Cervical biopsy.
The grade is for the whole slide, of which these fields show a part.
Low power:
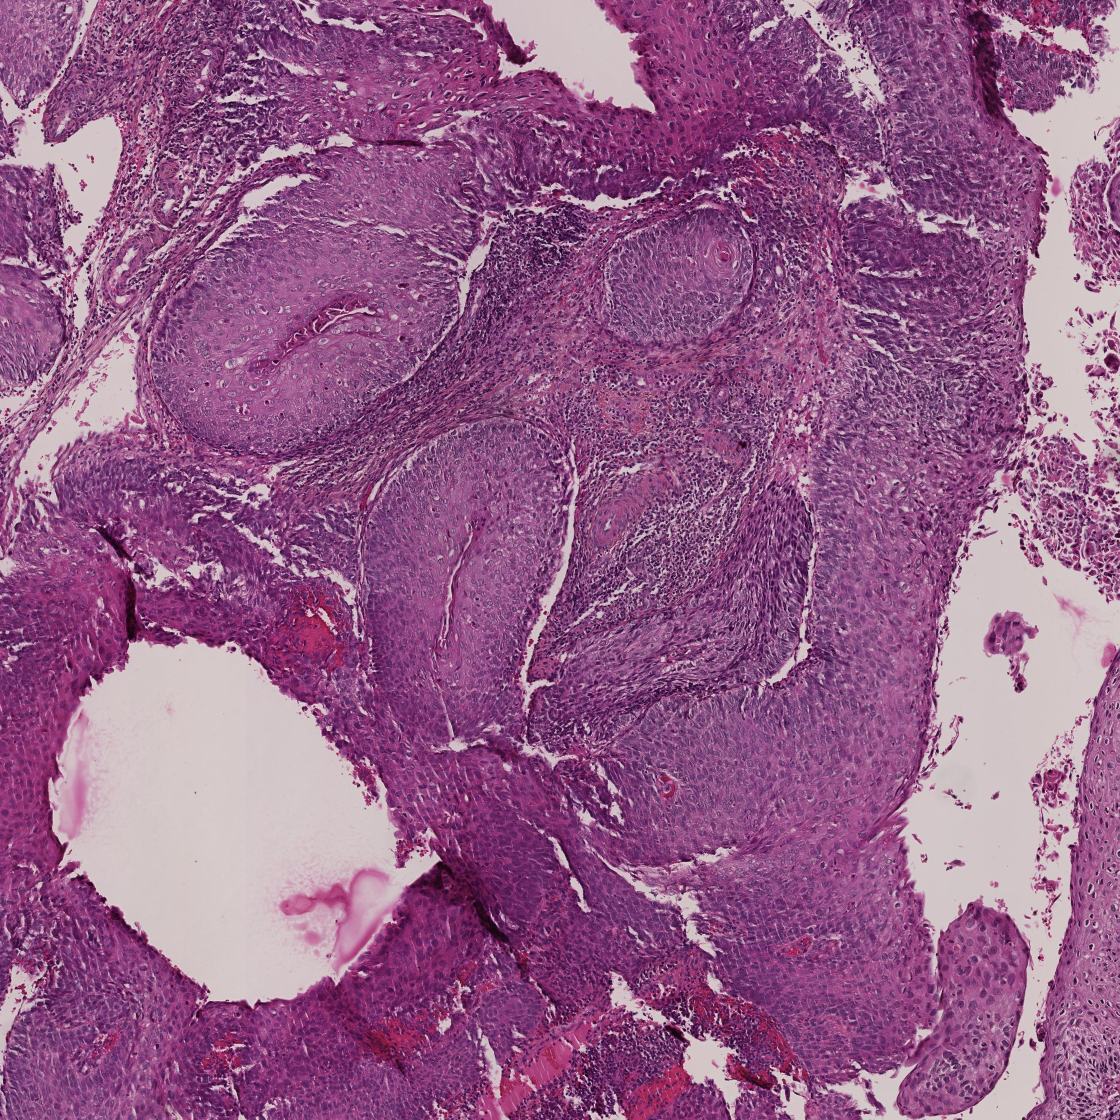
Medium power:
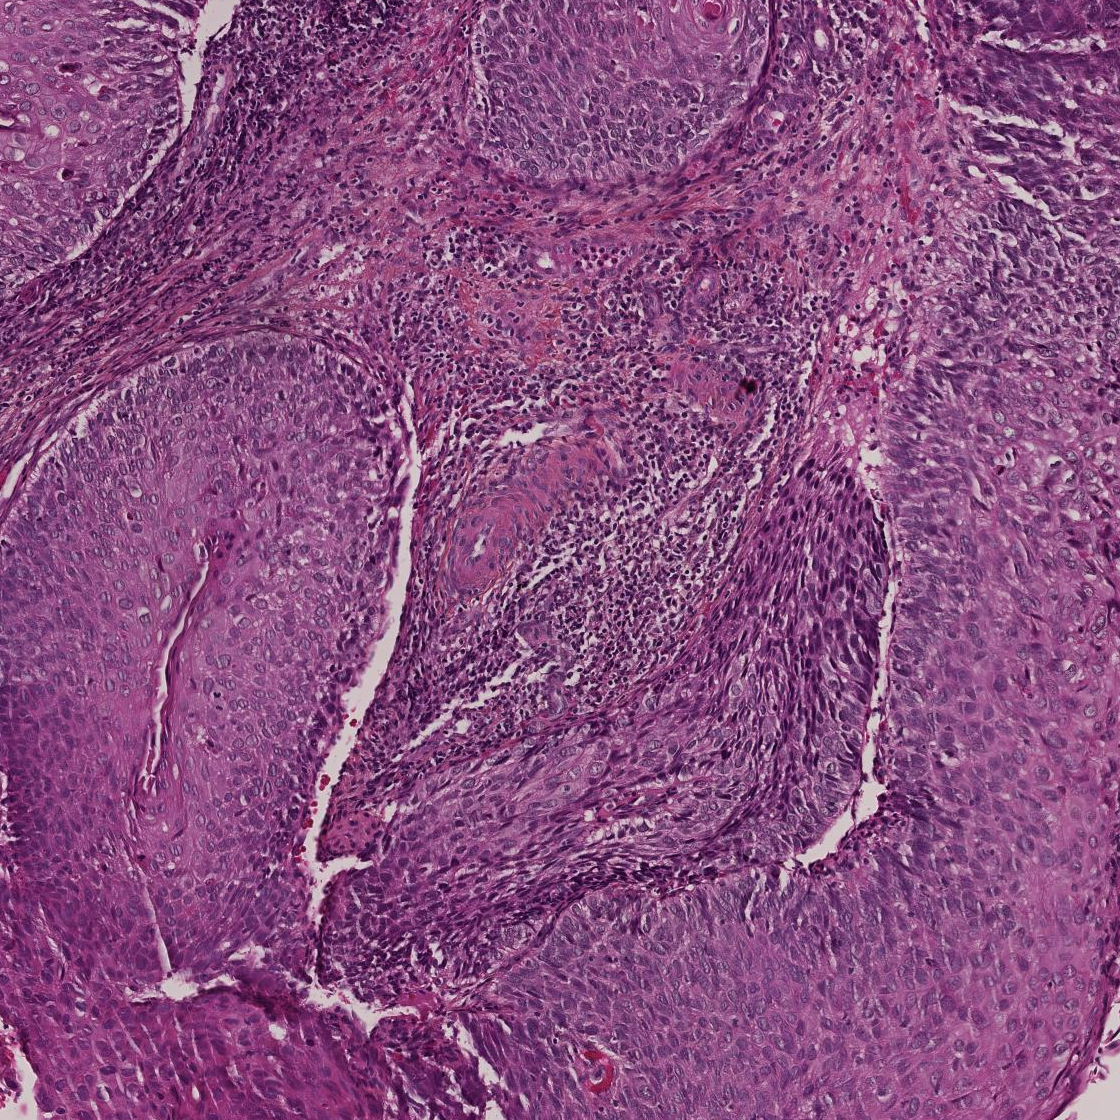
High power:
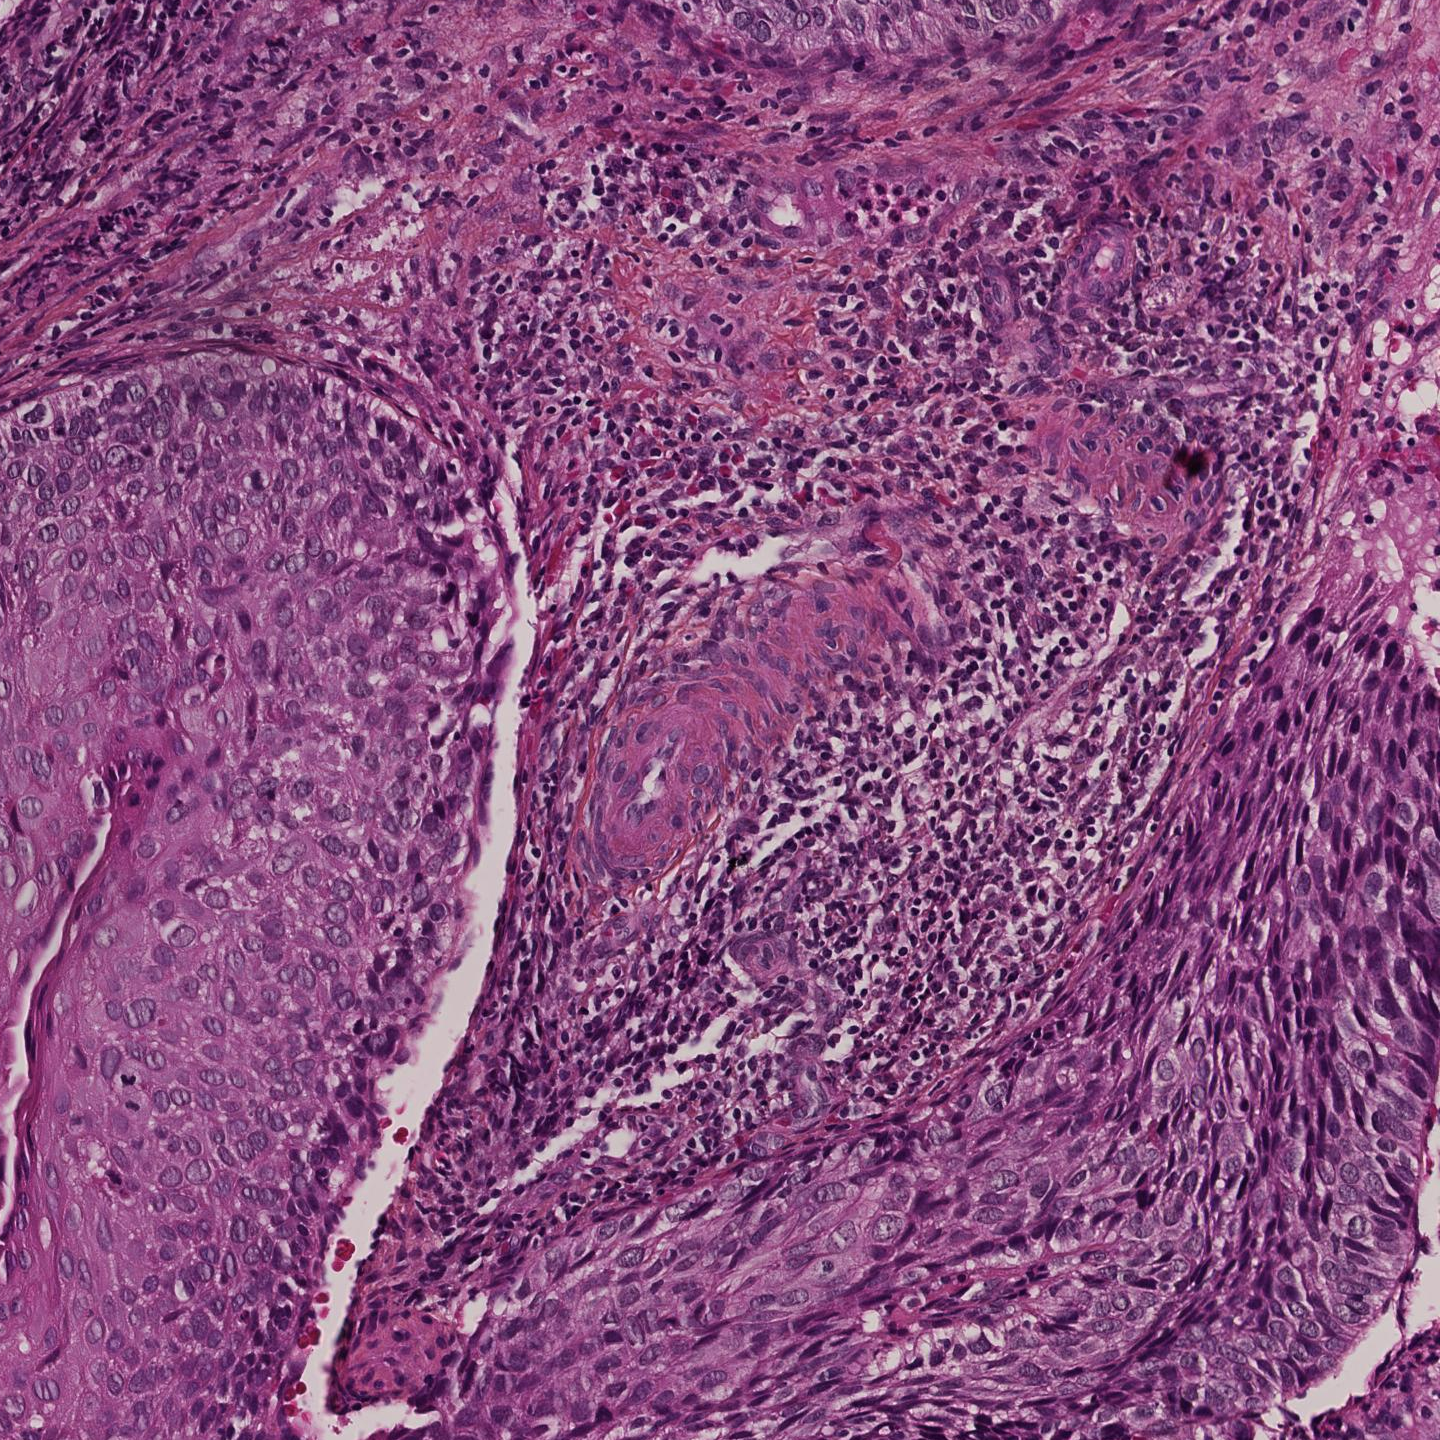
Most severe finding on the slide: invasive squamous carcinoma.